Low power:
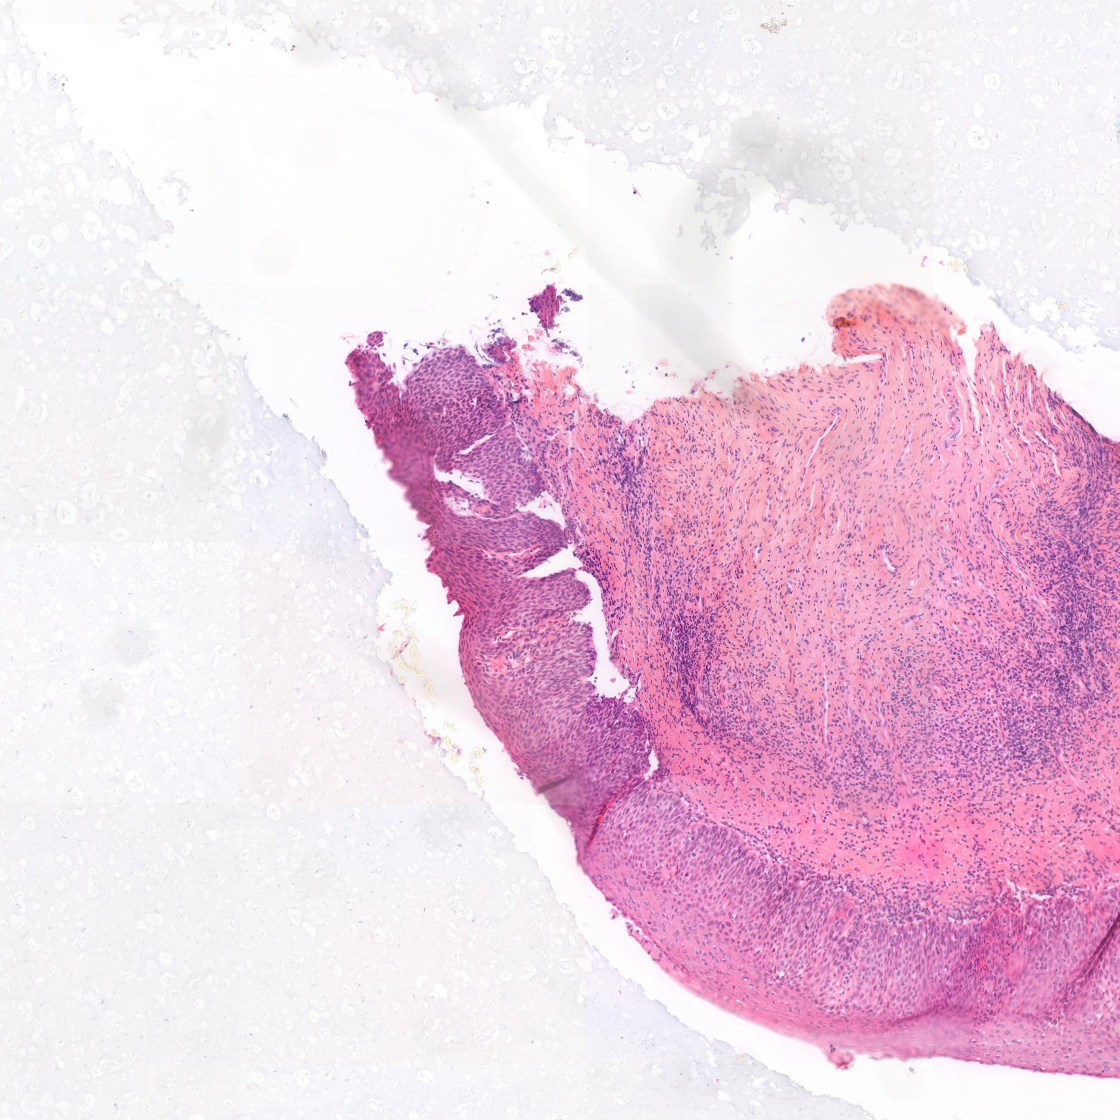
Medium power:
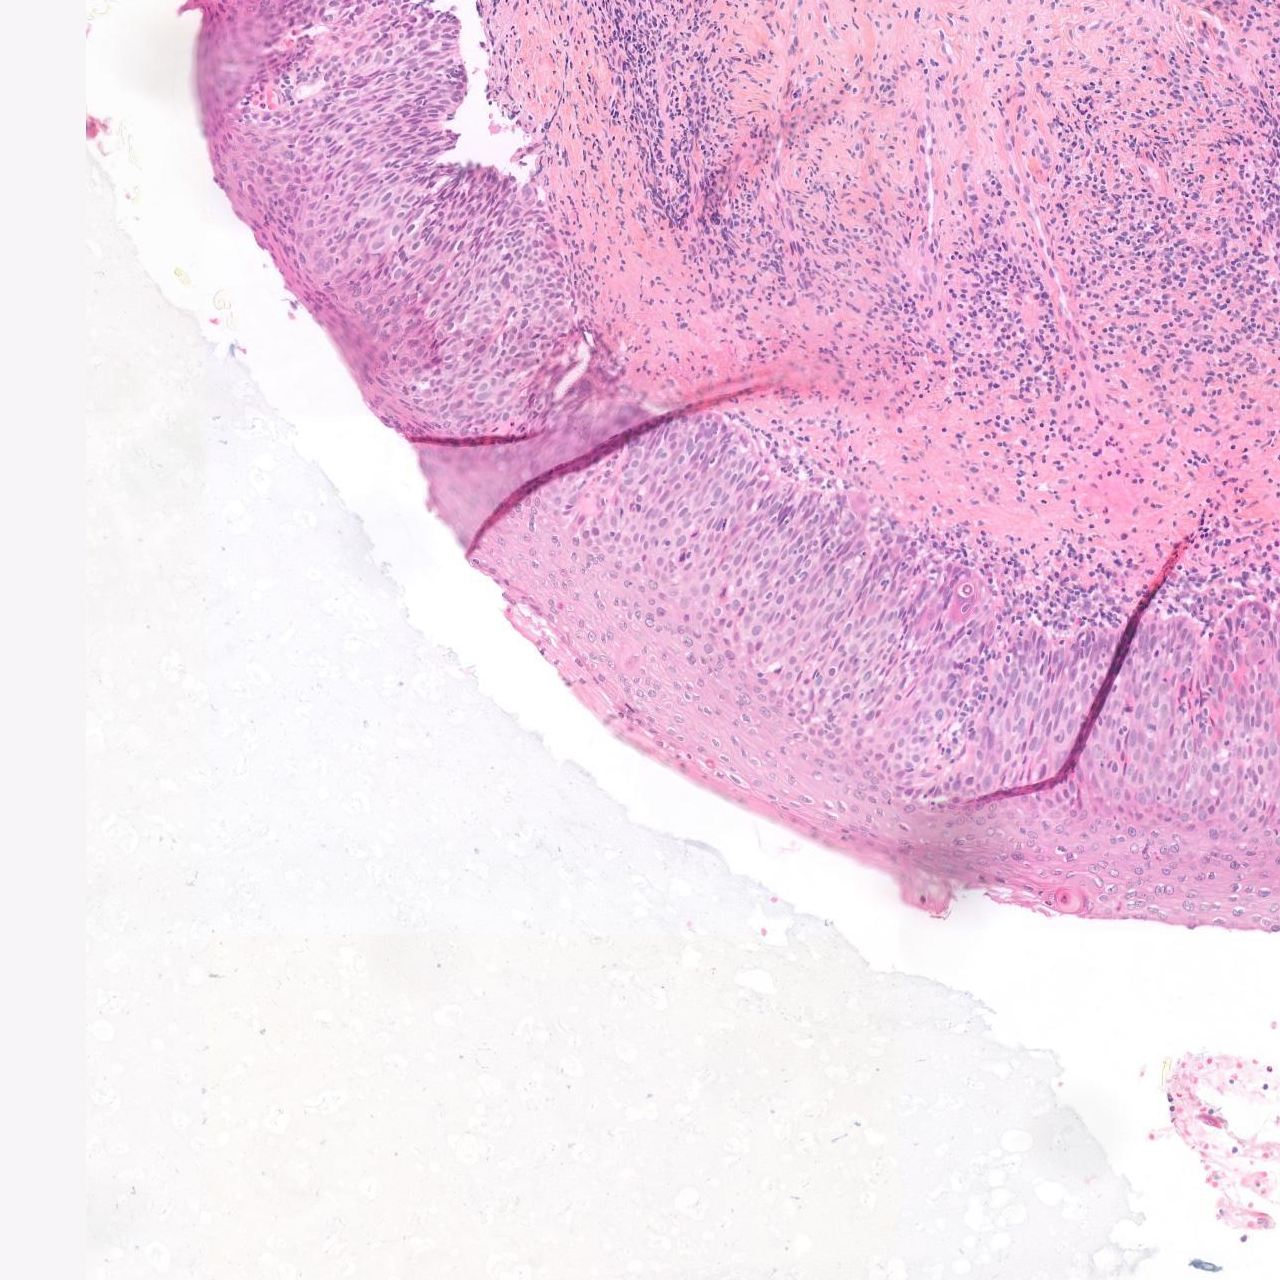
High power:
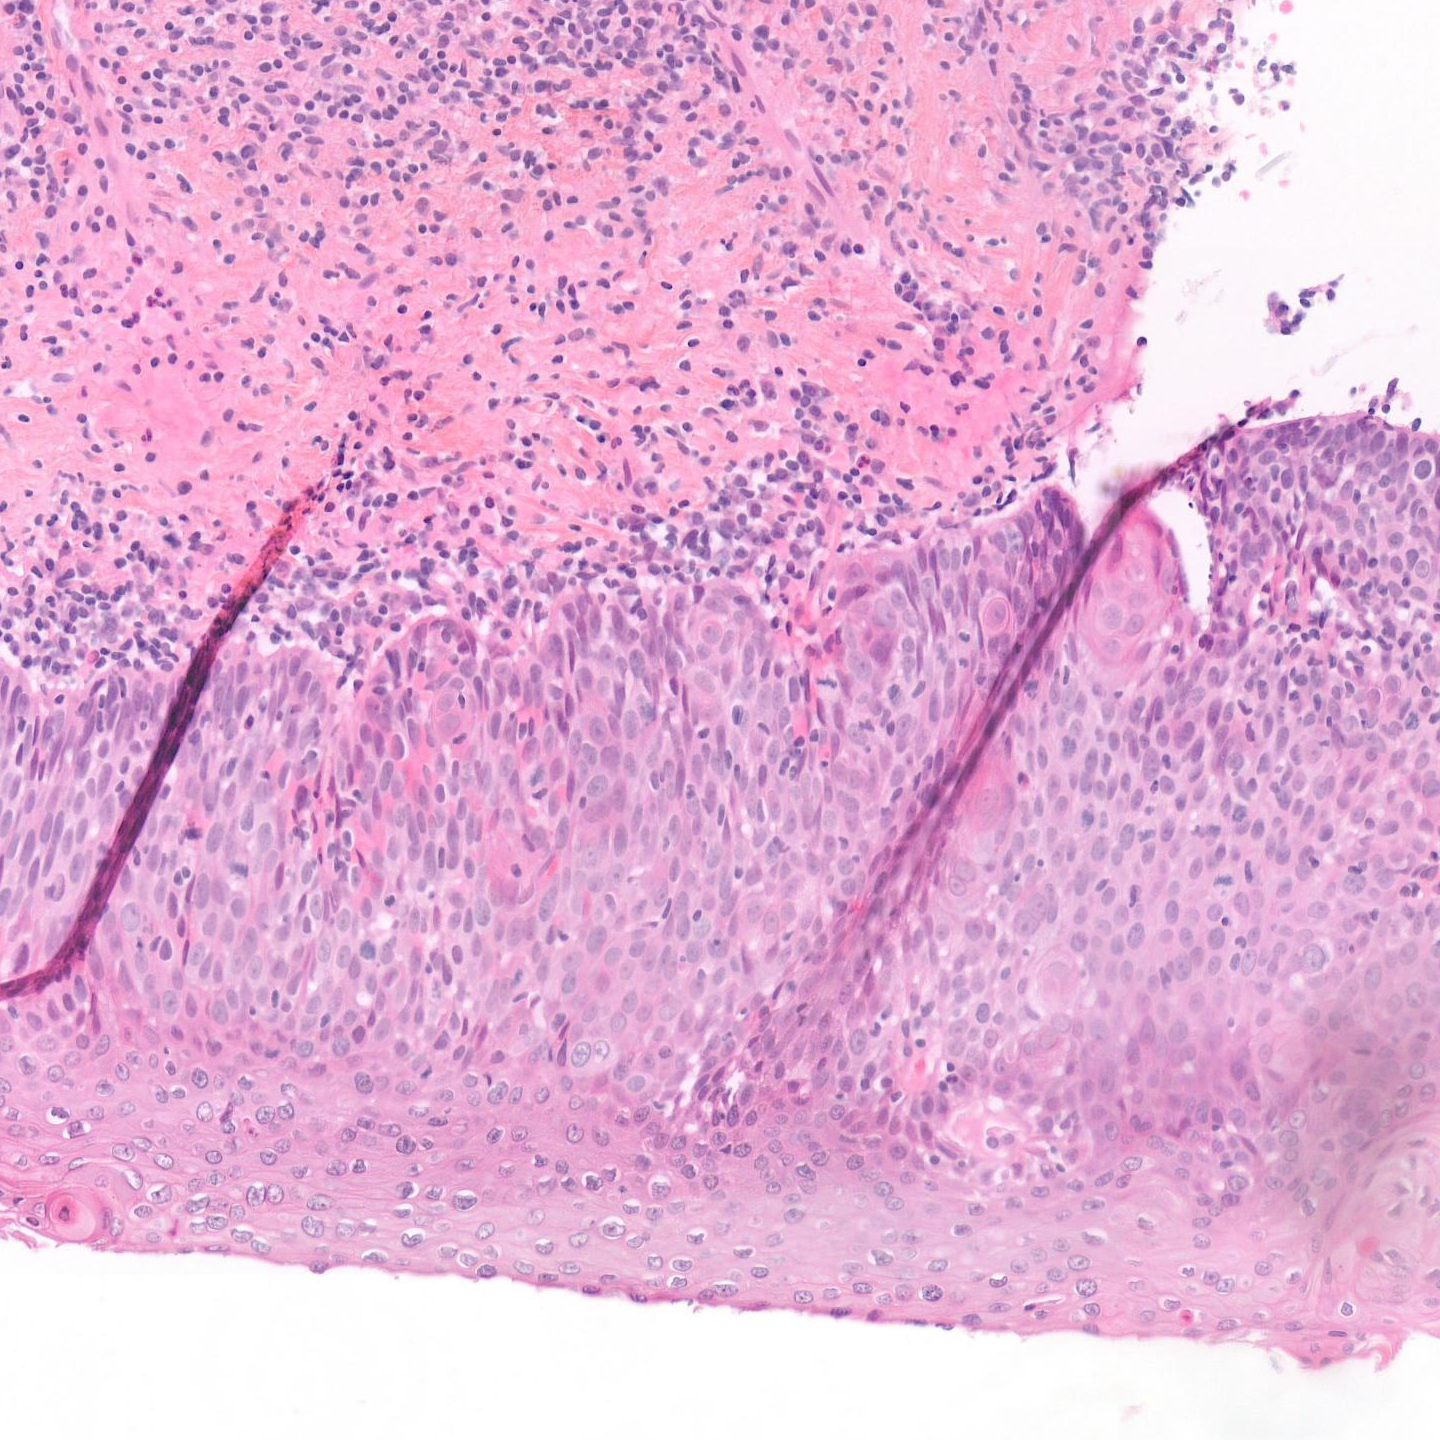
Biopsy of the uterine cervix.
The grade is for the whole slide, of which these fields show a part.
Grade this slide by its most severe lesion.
Slide grade: HSIL (high-grade squamous intraepithelial lesion).